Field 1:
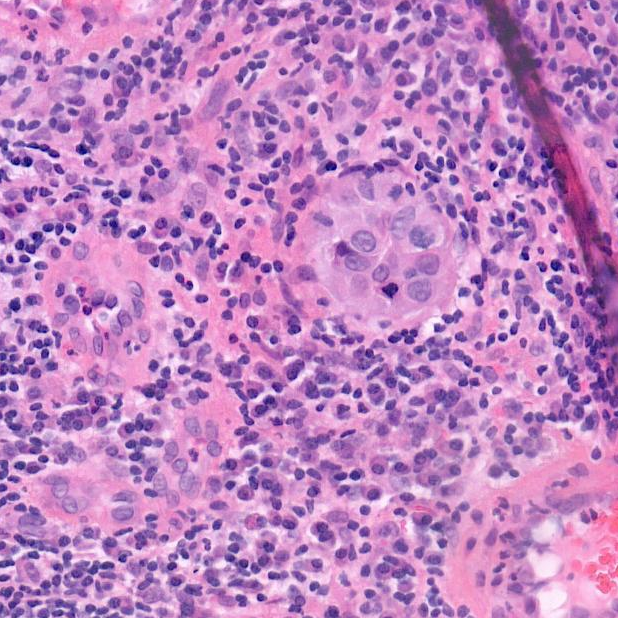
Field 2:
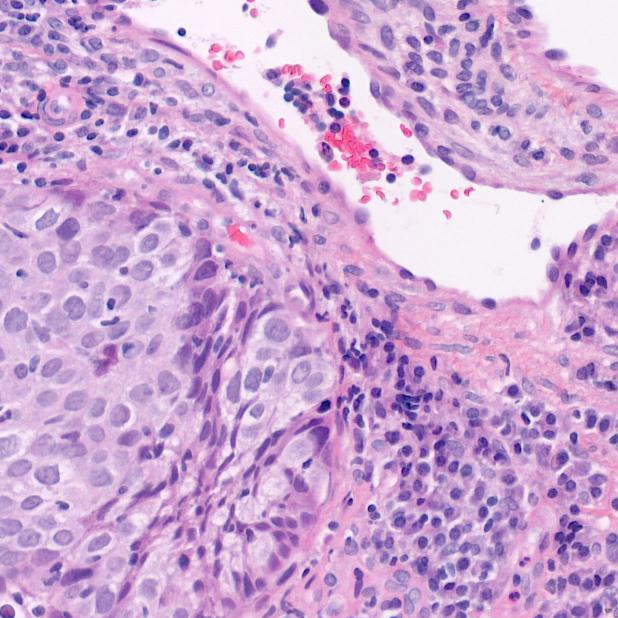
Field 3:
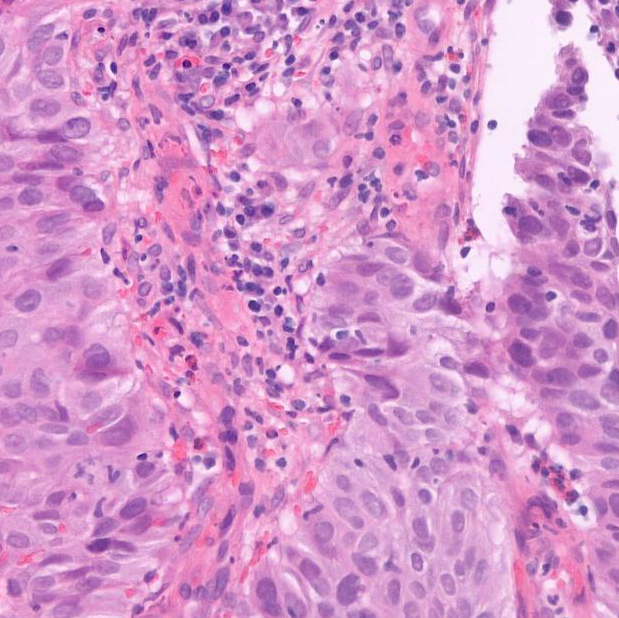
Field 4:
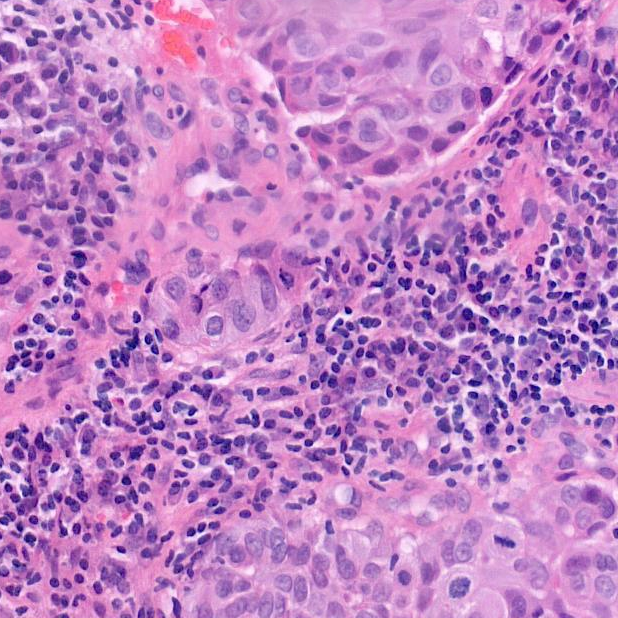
Cervical biopsy.
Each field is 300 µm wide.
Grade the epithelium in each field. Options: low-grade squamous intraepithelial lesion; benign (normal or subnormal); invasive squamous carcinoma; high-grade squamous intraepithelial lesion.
Field 1: invasive squamous carcinoma.
Field 2: invasive squamous carcinoma.
Field 3: invasive squamous carcinoma.
Field 4: invasive squamous carcinoma.